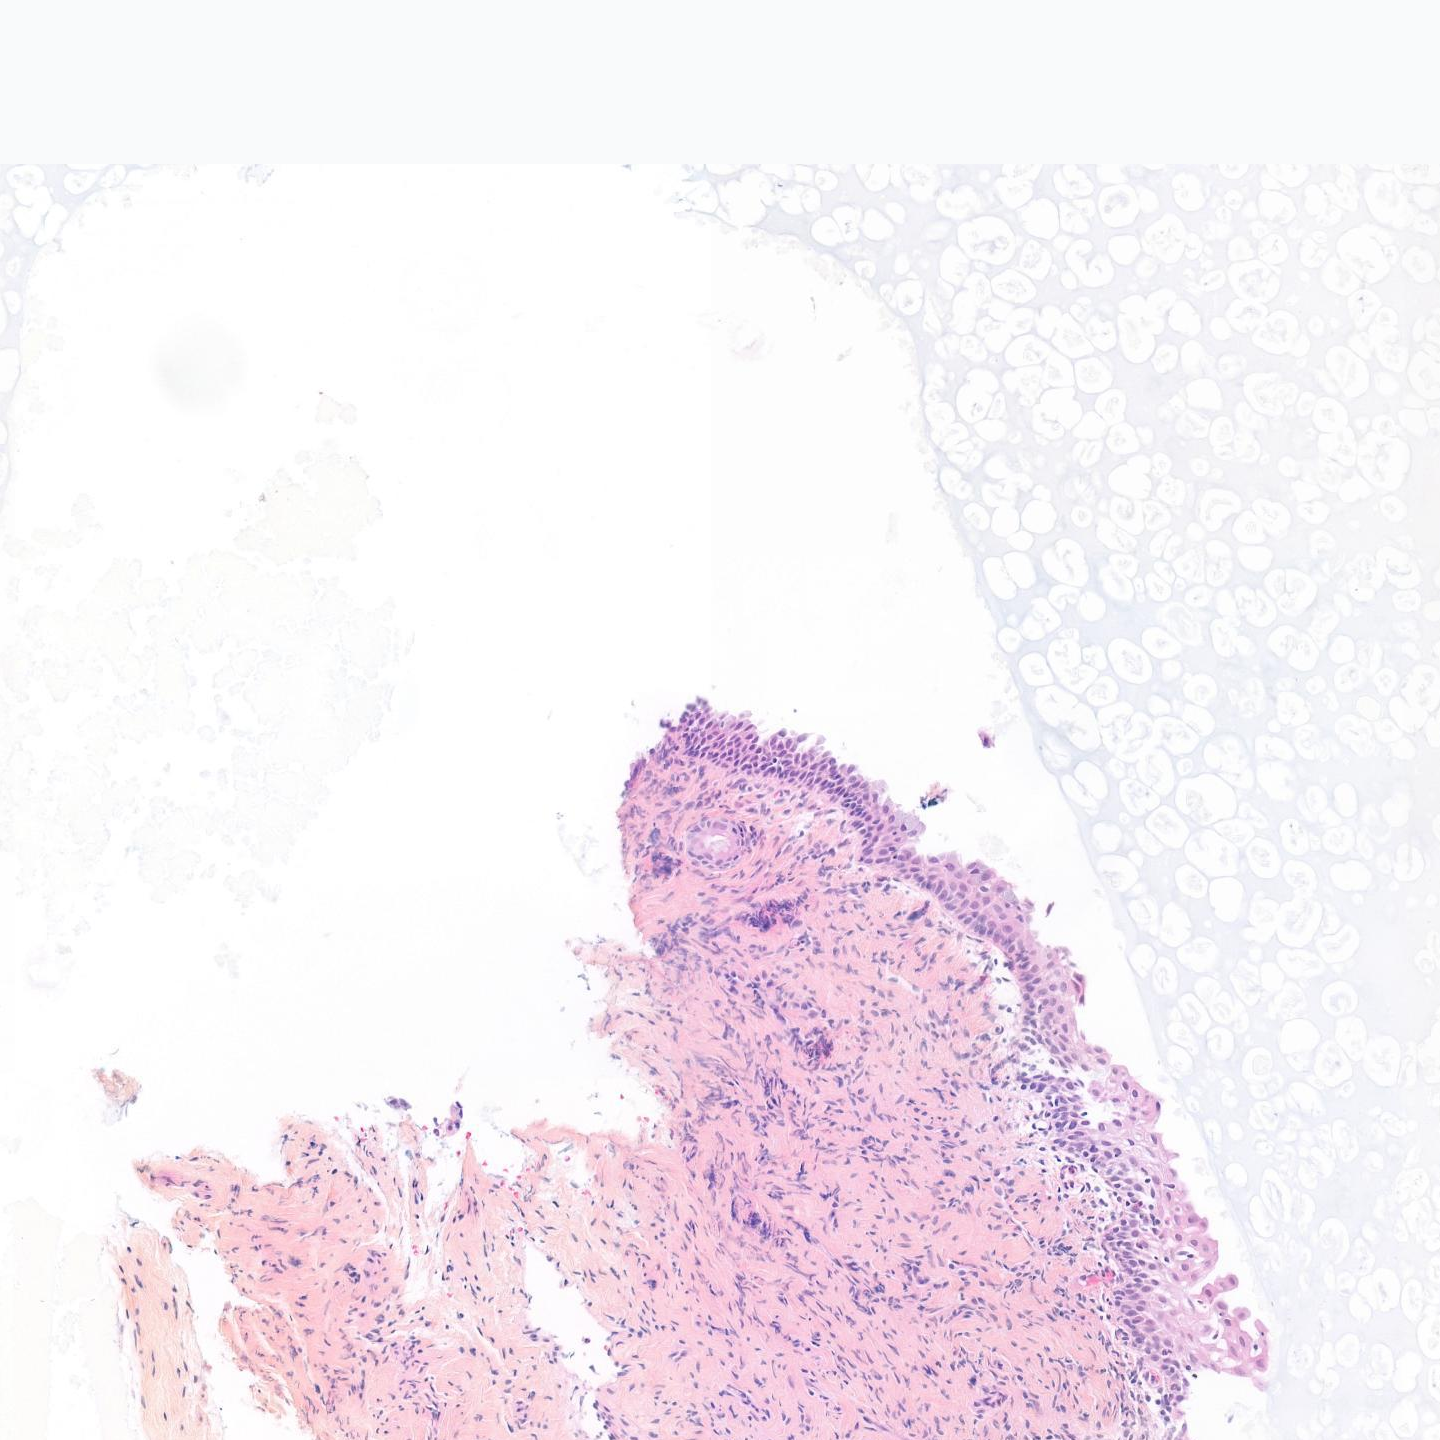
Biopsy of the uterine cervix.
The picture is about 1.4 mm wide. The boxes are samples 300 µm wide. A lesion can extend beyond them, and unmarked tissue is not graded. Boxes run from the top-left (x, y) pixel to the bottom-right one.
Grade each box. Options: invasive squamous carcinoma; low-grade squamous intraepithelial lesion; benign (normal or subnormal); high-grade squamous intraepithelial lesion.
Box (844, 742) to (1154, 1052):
Benign (normal or subnormal).